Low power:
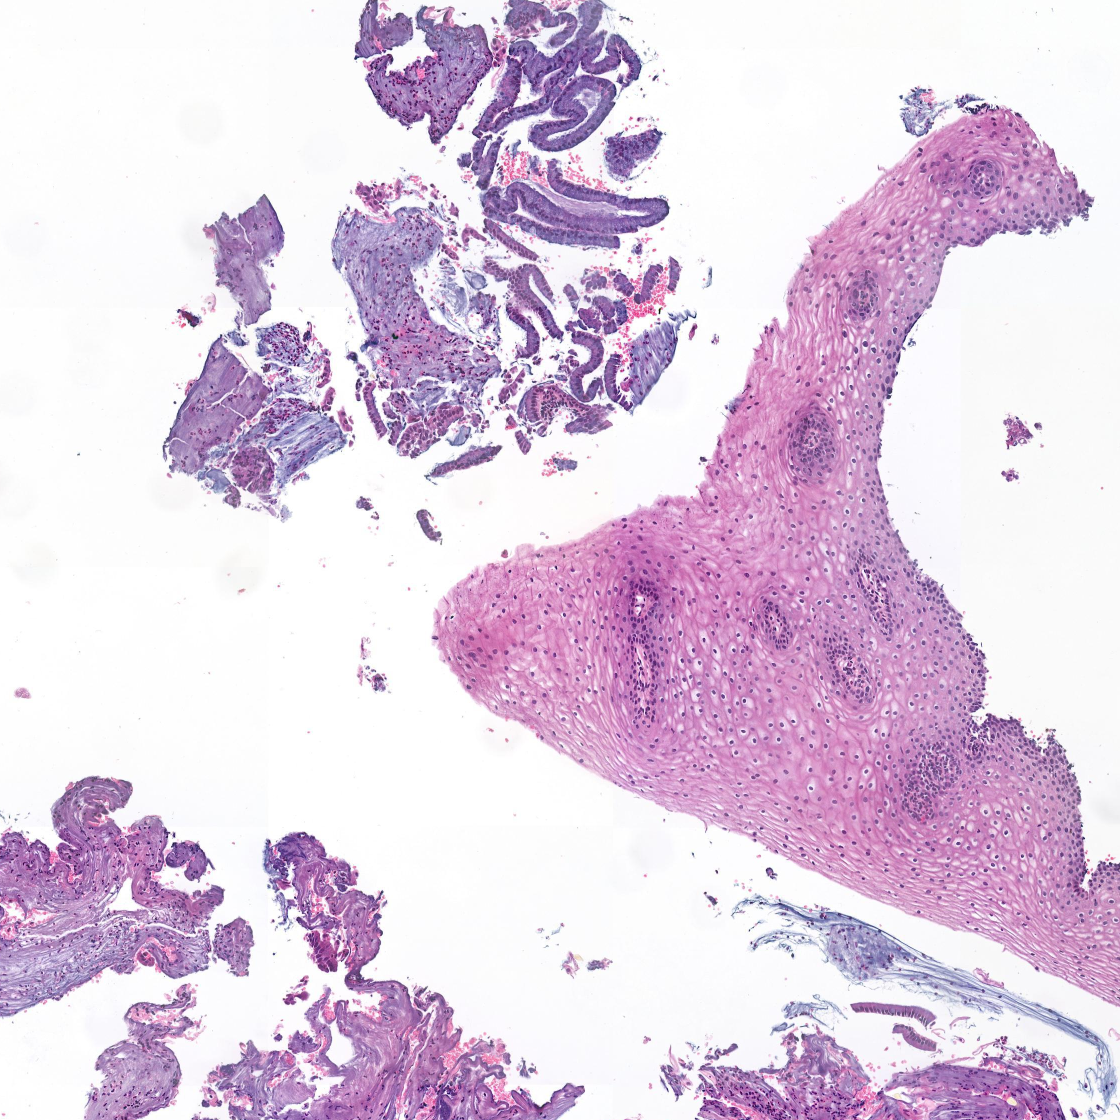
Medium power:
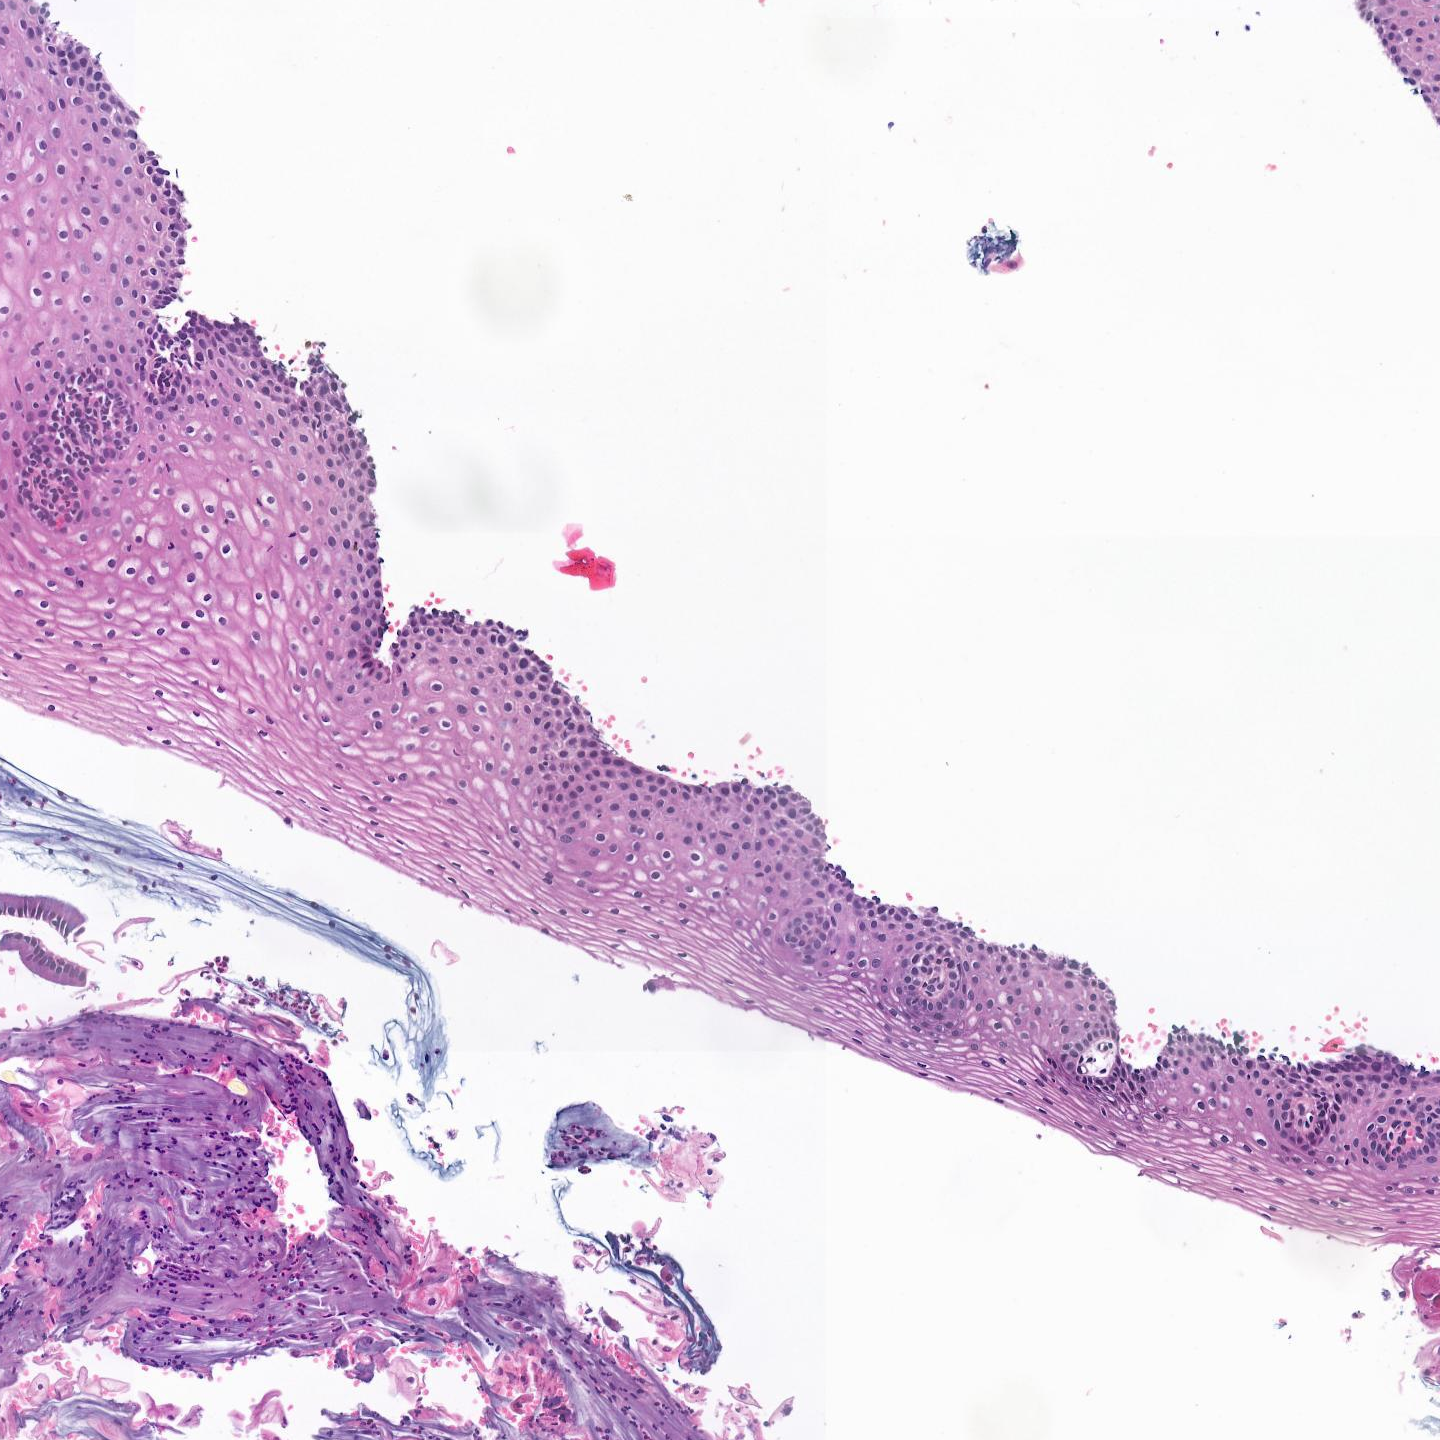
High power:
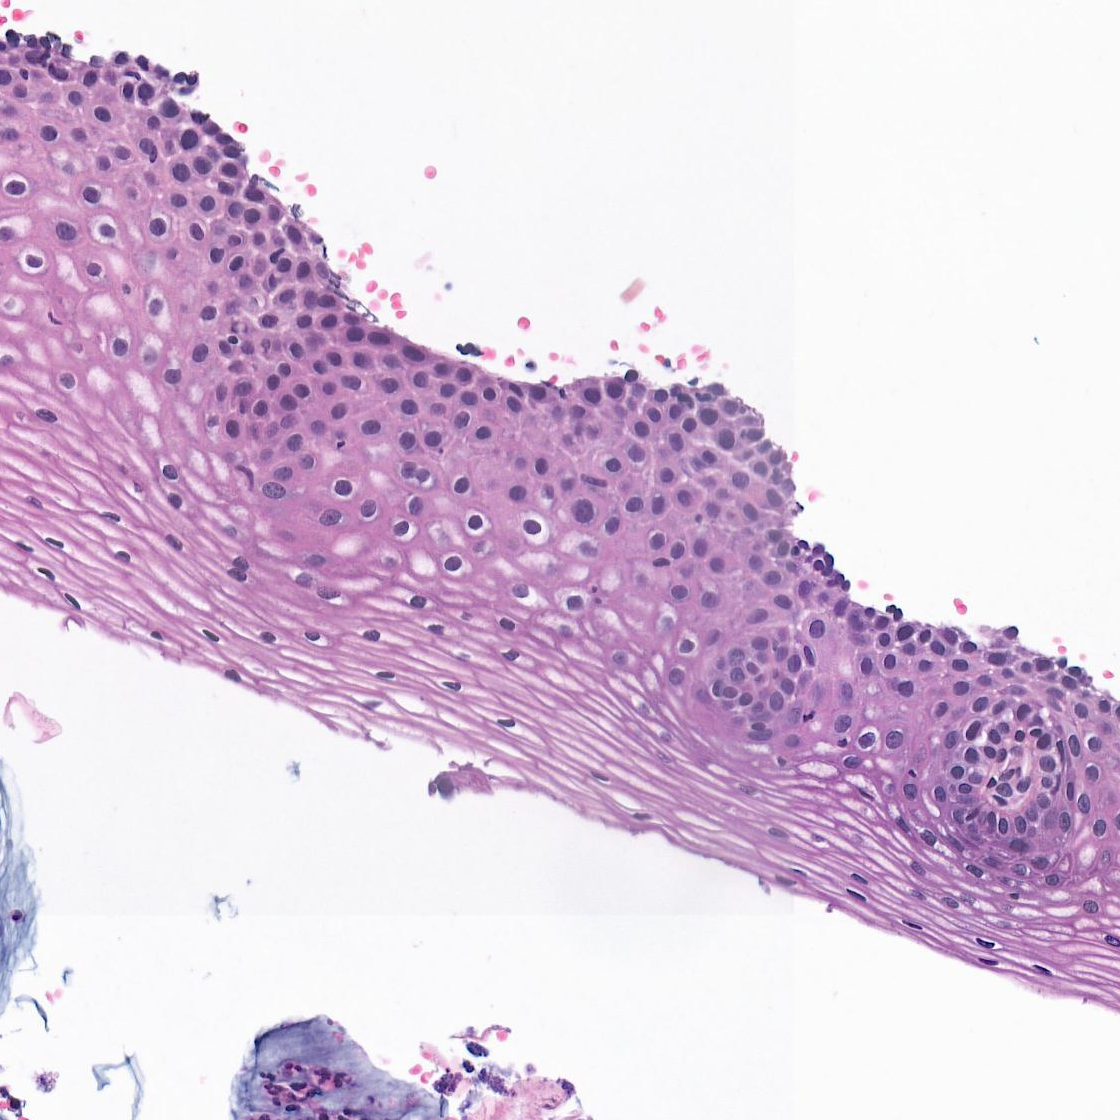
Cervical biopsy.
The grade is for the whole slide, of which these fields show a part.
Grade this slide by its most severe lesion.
Benign (normal or subnormal).